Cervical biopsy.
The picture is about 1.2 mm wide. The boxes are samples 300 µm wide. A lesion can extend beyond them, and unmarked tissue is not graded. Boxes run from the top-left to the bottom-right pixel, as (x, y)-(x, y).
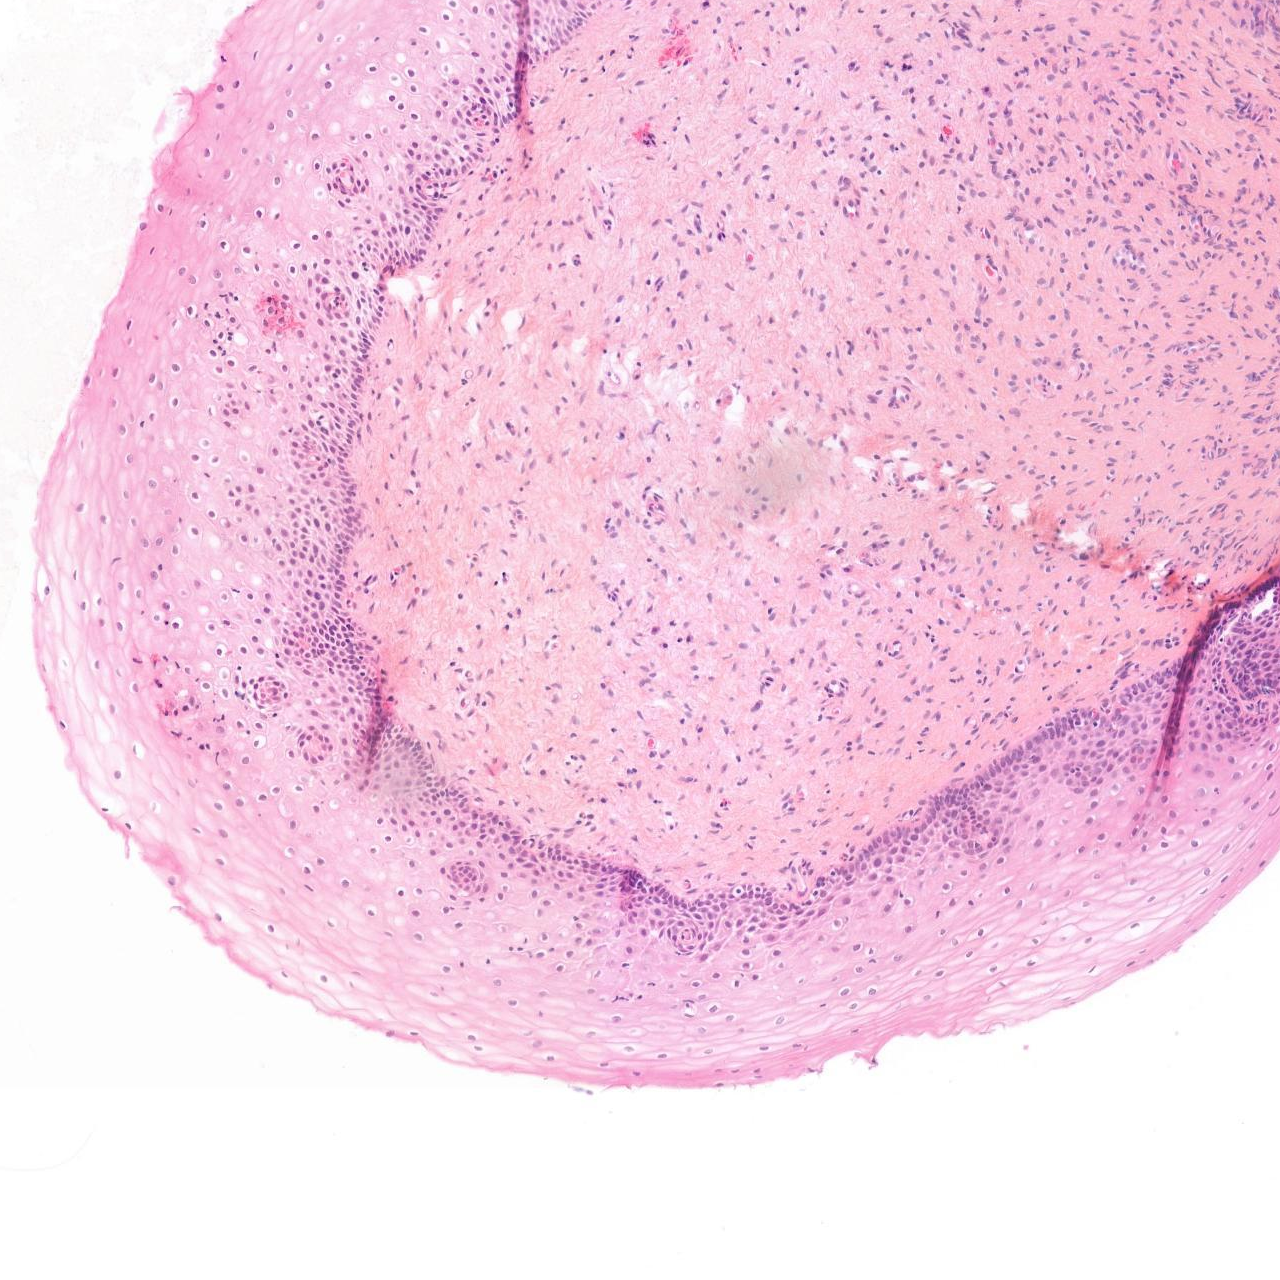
Benign (normal or subnormal): (365, 0)-(675, 229); (202, 250)-(512, 559); (1056, 486)-(1280, 795); (302, 636)-(612, 945); (695, 709)-(1005, 1018)